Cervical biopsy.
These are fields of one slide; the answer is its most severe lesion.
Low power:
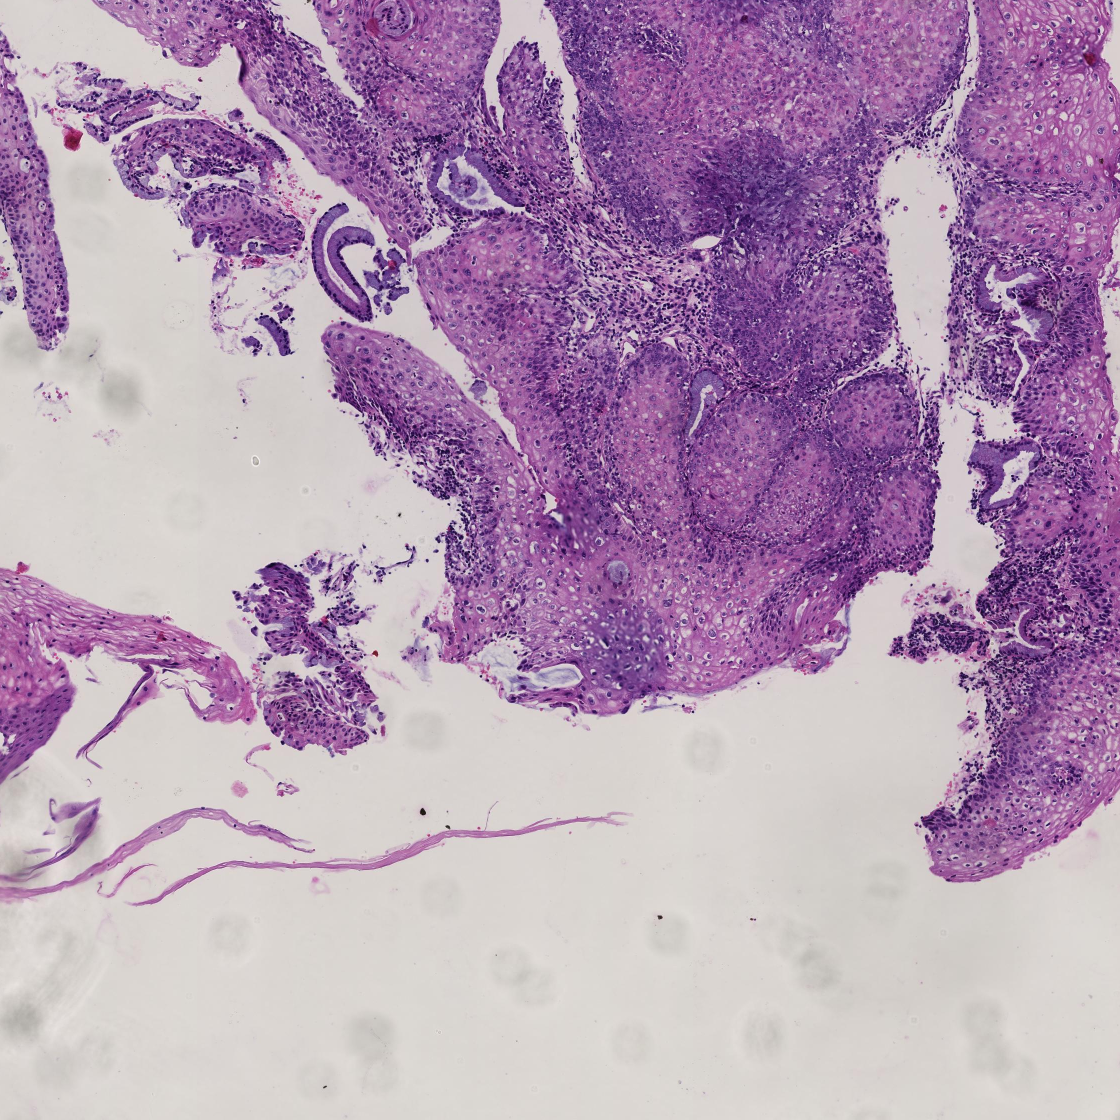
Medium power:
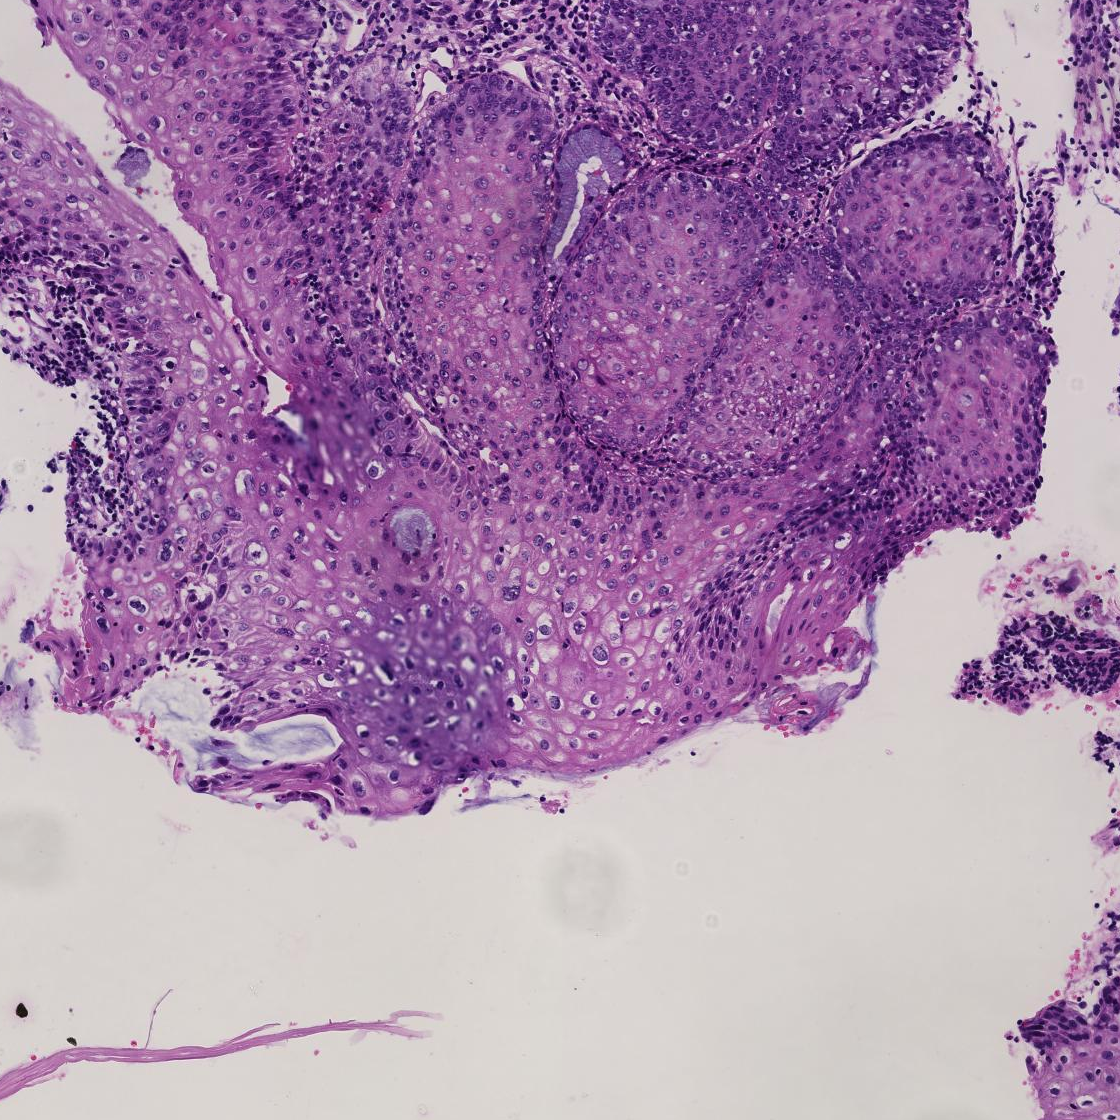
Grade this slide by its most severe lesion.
Slide grade: LSIL (low-grade squamous intraepithelial lesion).